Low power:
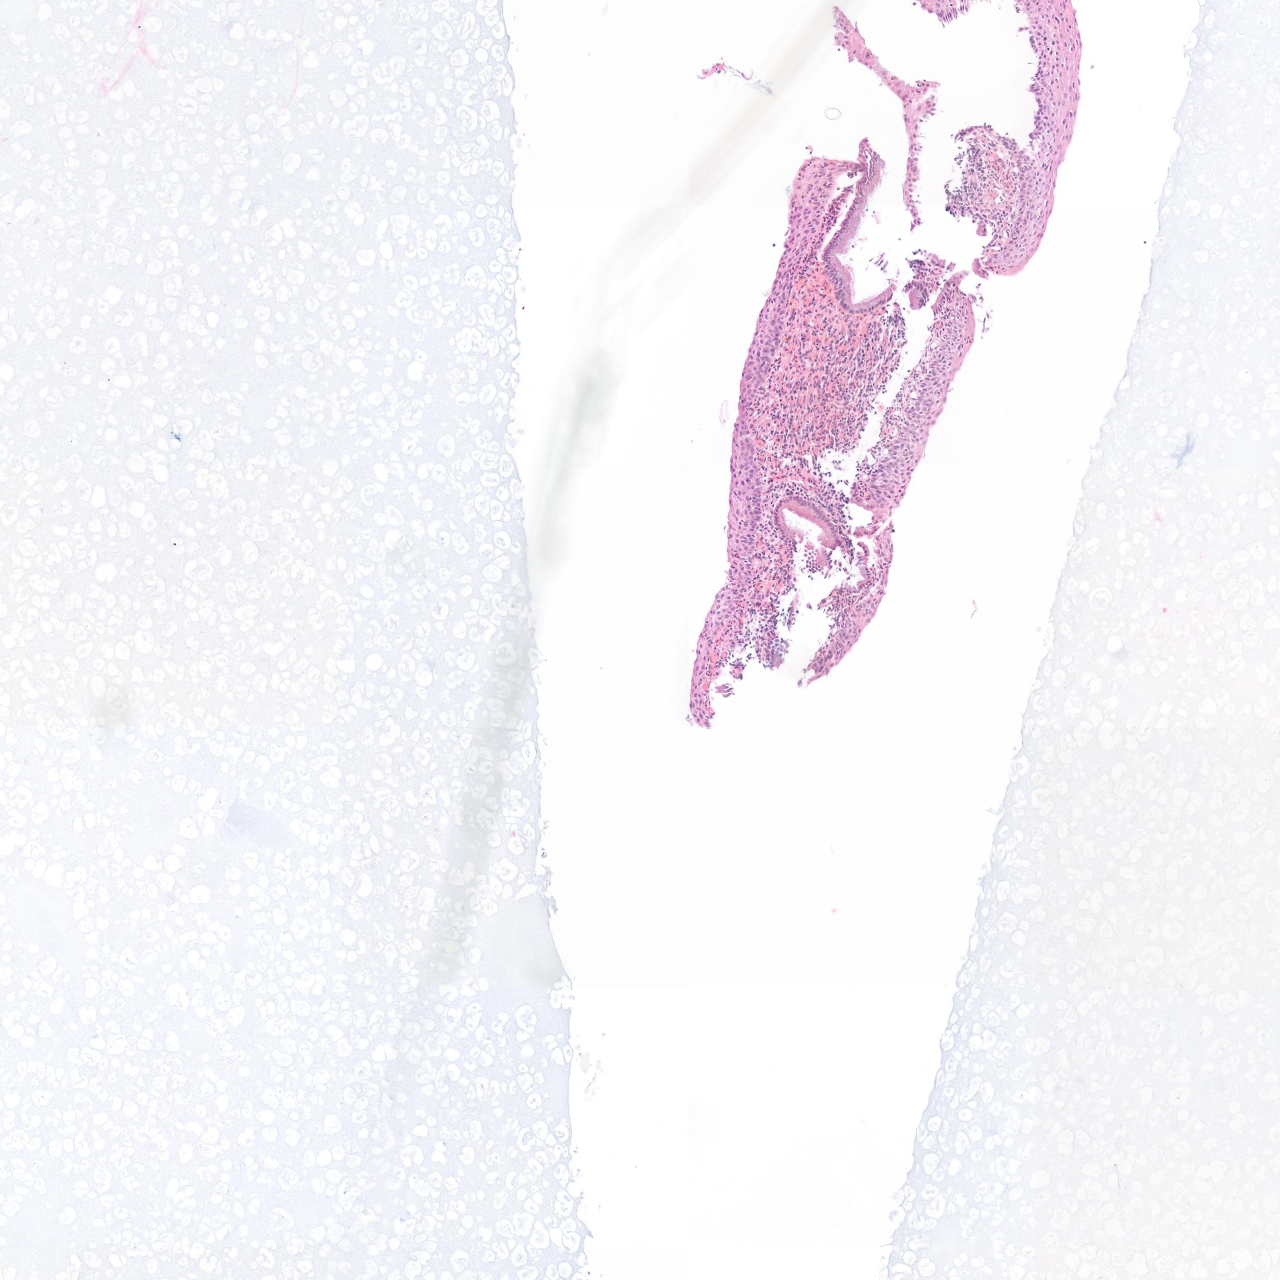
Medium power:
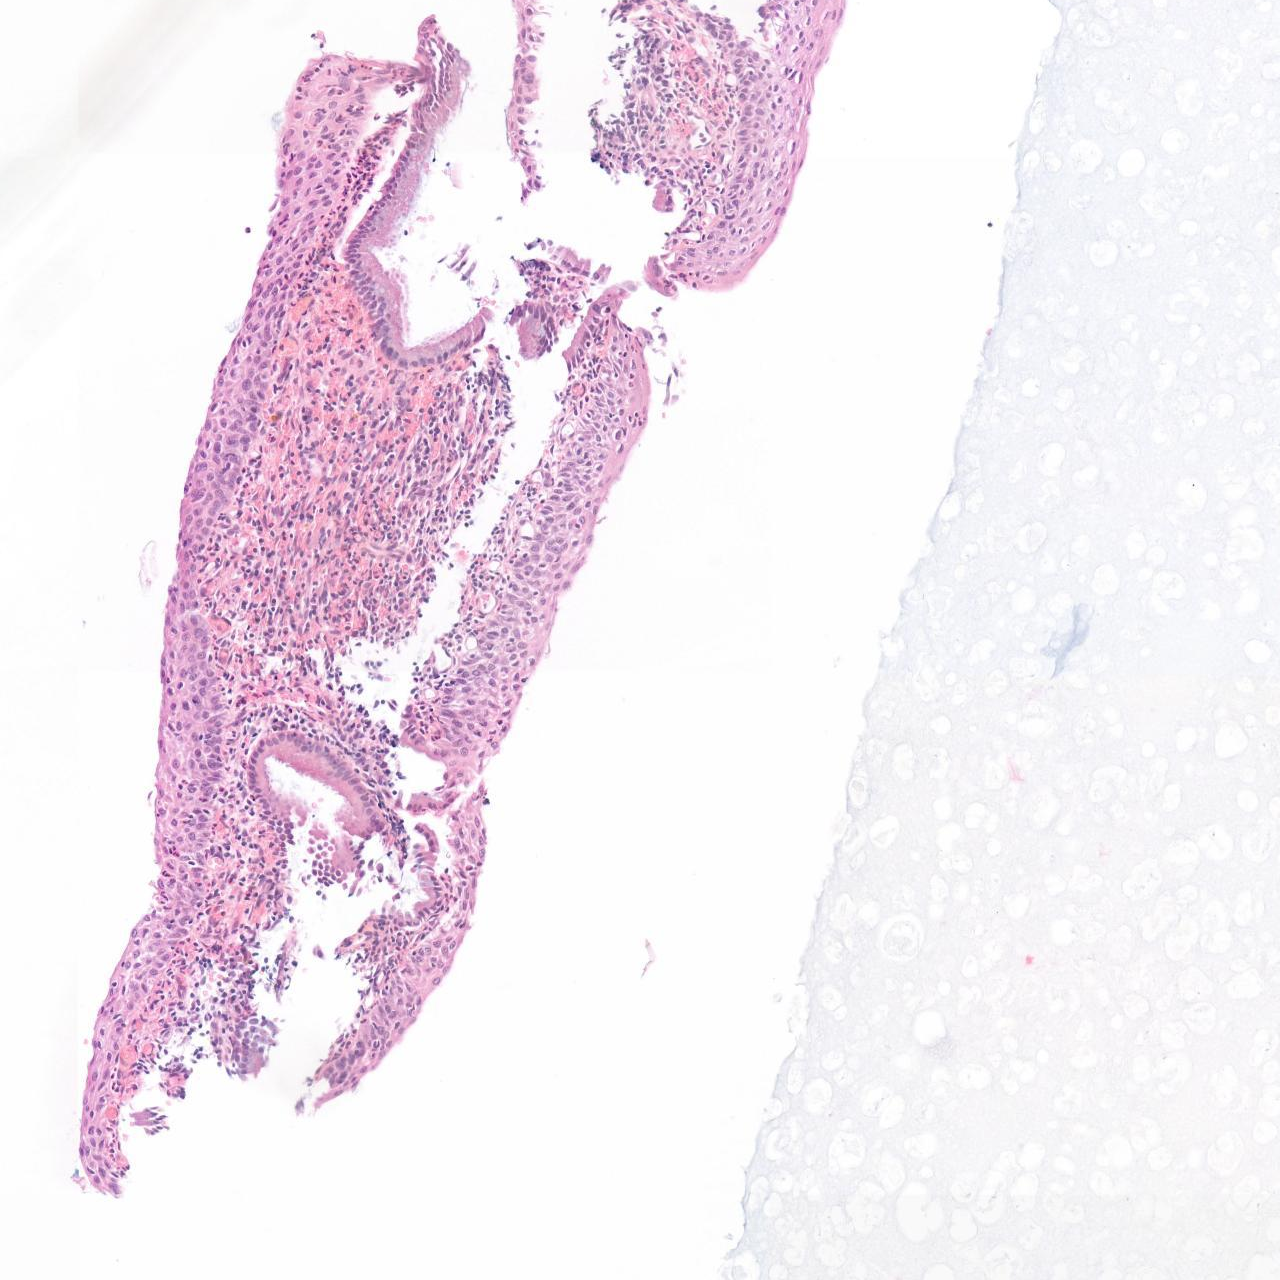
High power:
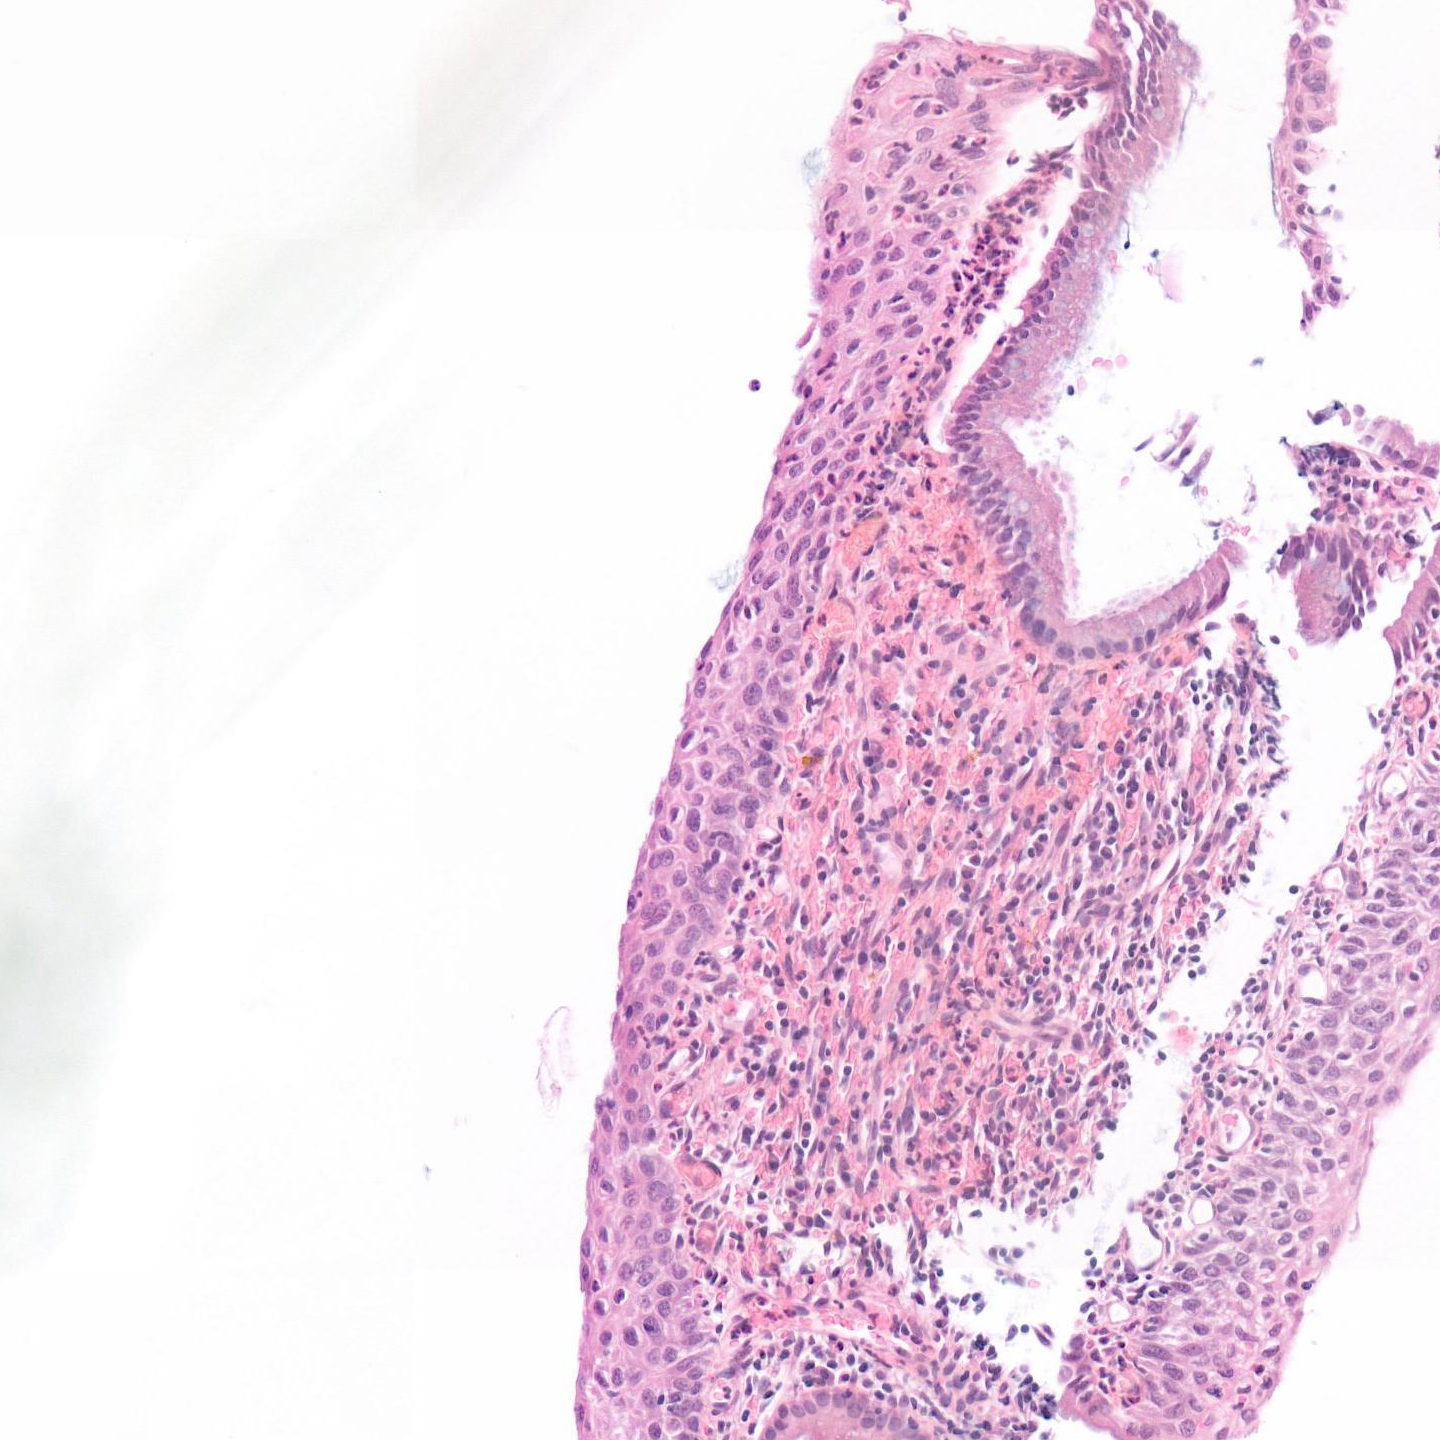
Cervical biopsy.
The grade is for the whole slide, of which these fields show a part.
Low-grade squamous intraepithelial lesion.